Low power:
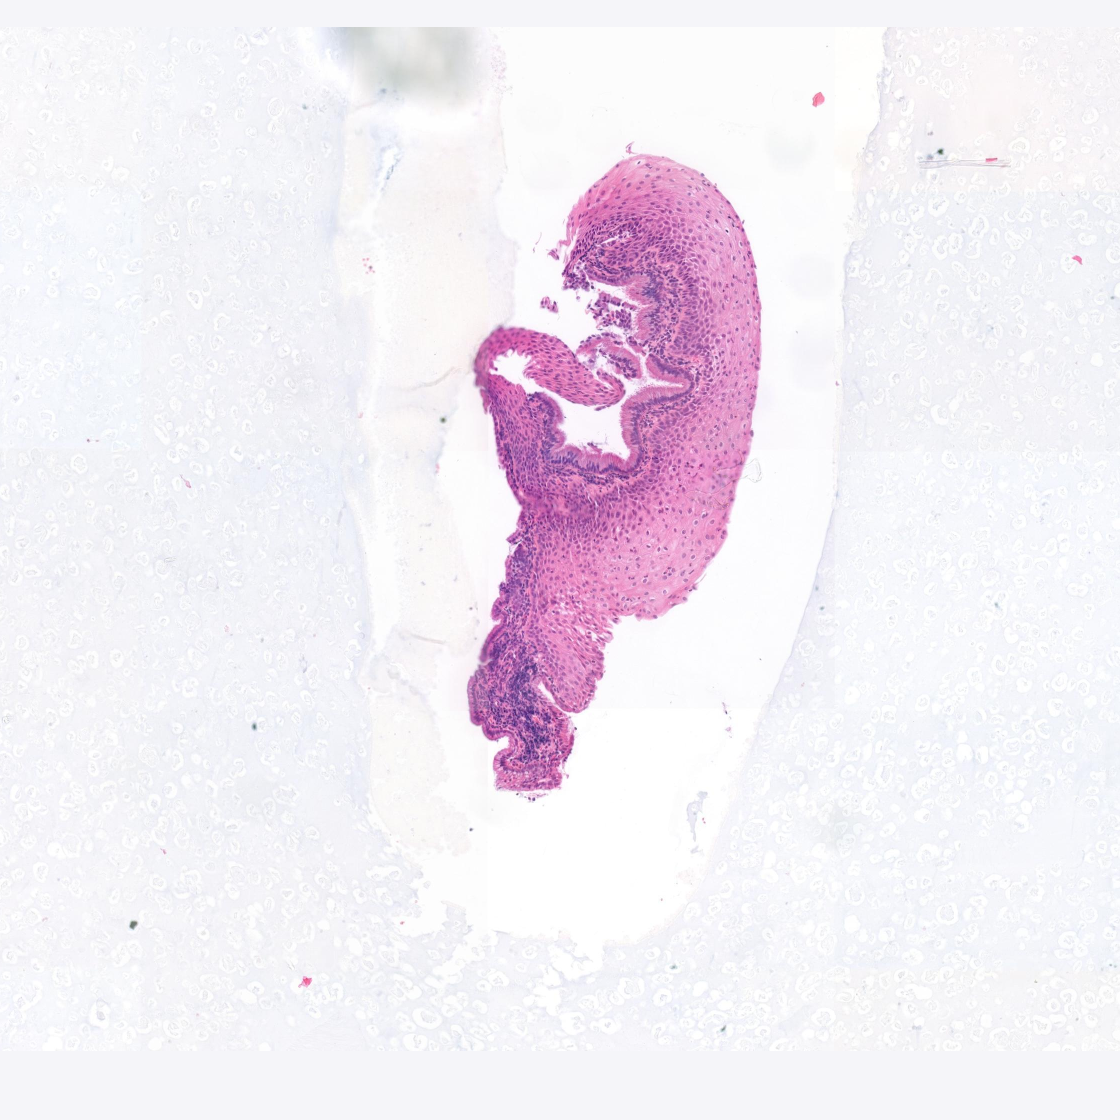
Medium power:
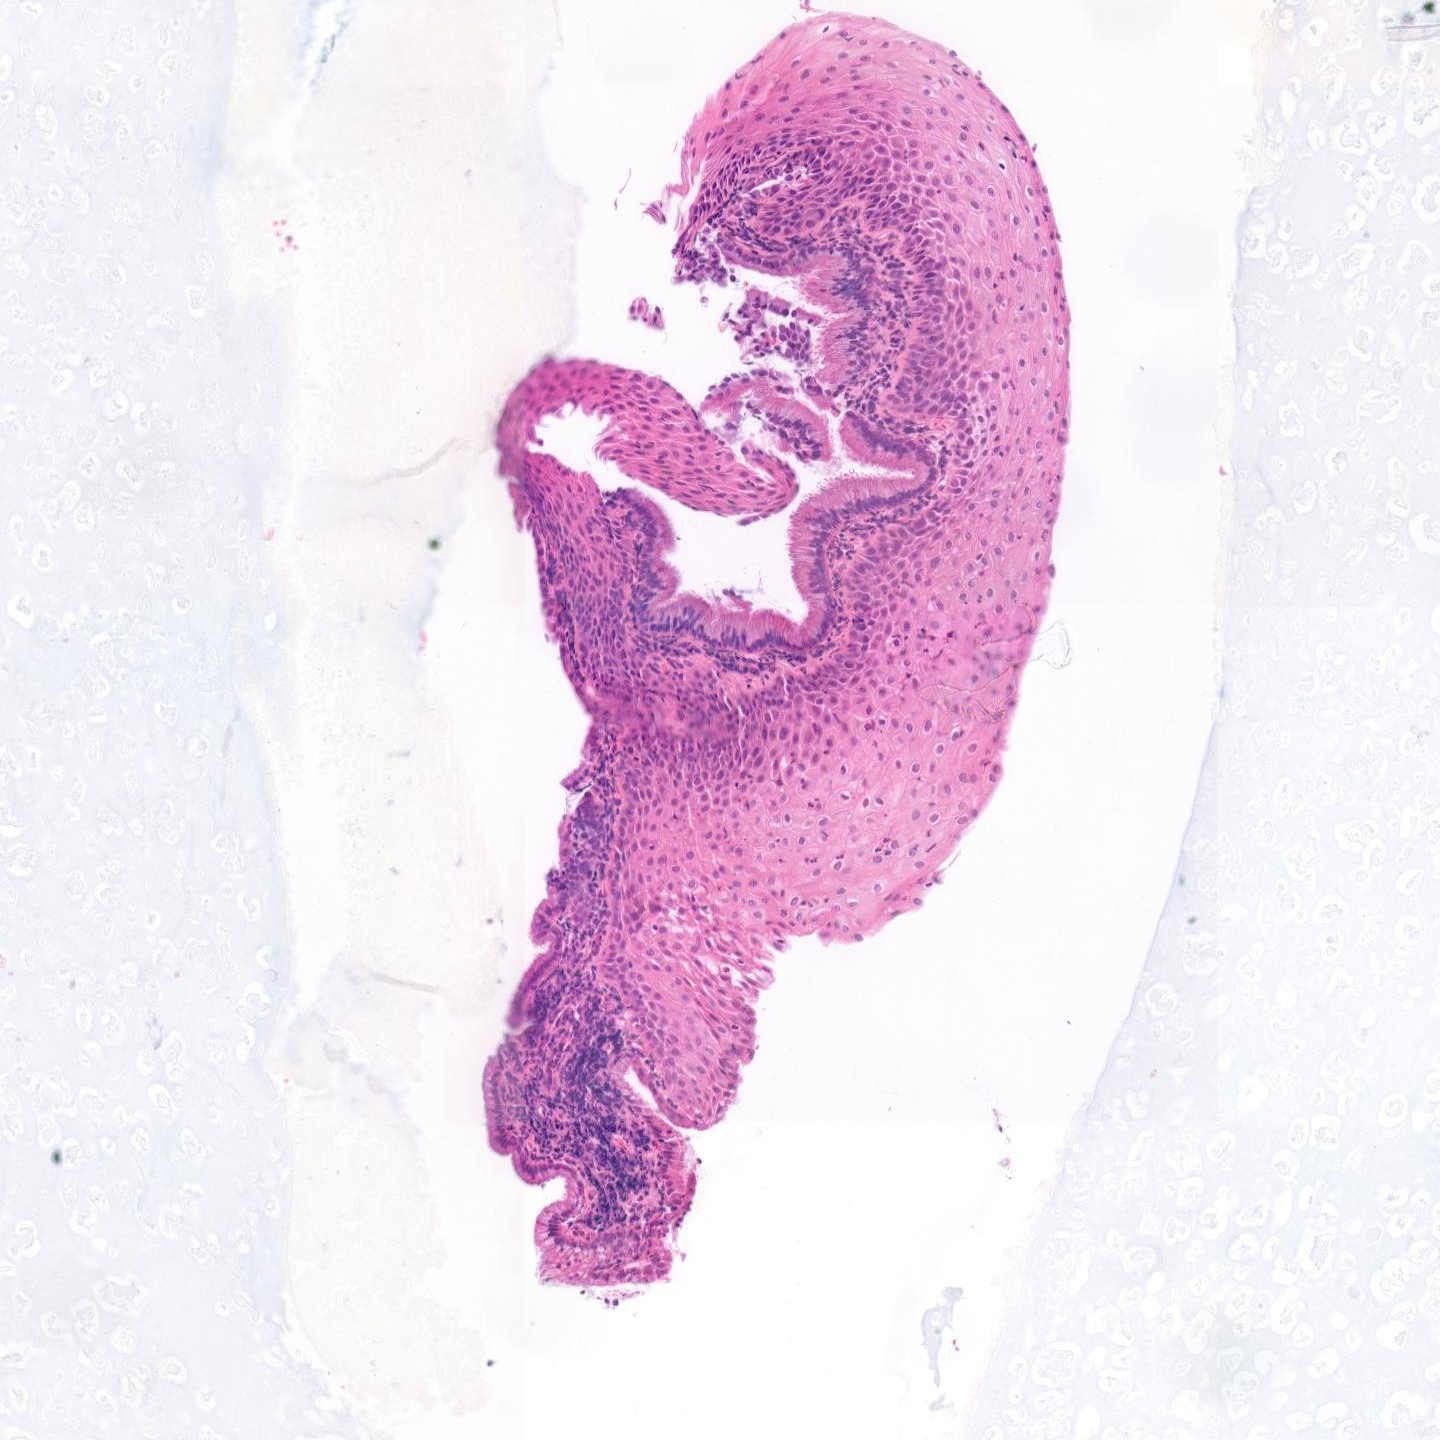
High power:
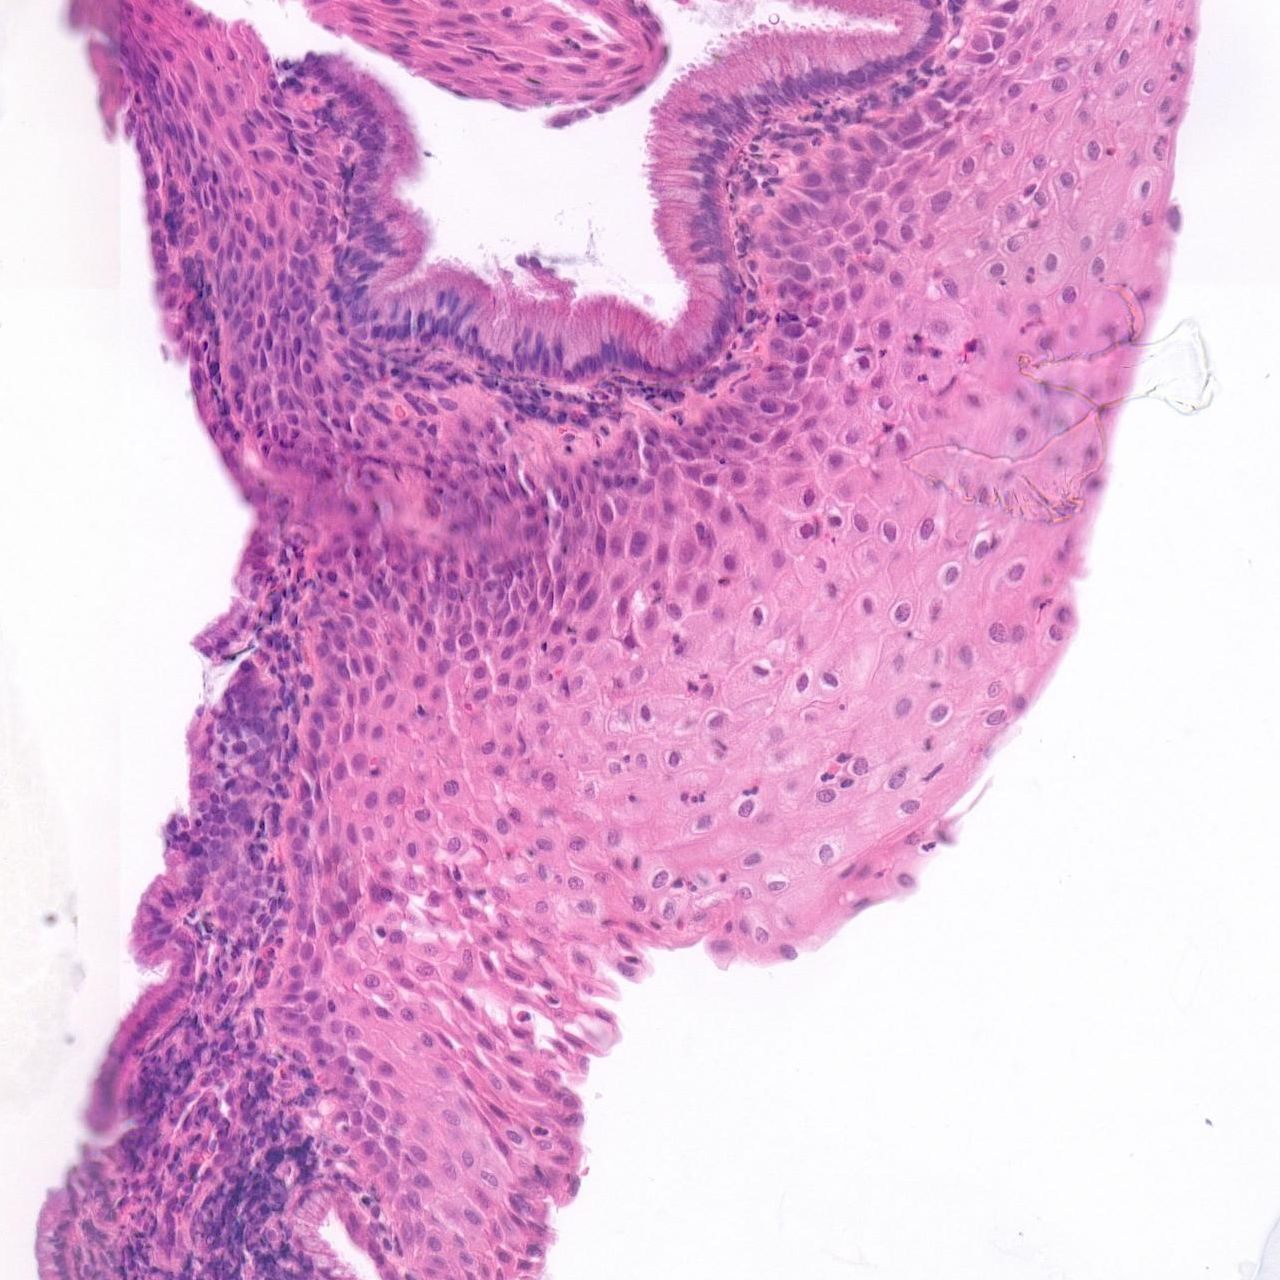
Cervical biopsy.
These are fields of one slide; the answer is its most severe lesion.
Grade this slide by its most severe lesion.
Benign.